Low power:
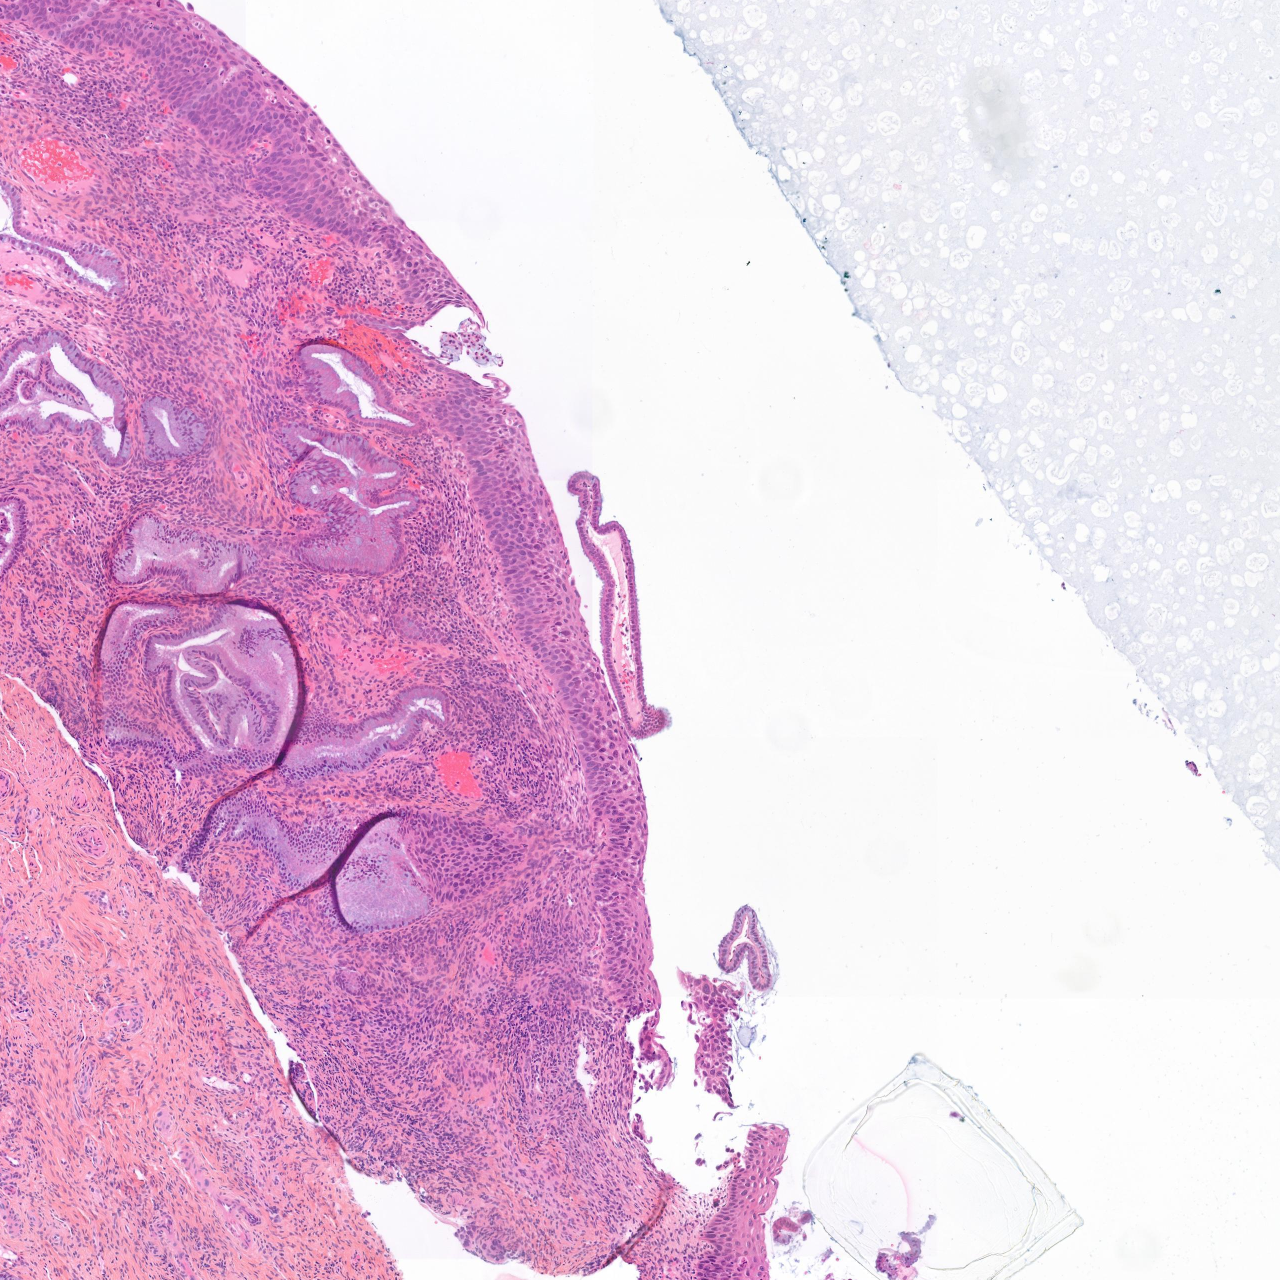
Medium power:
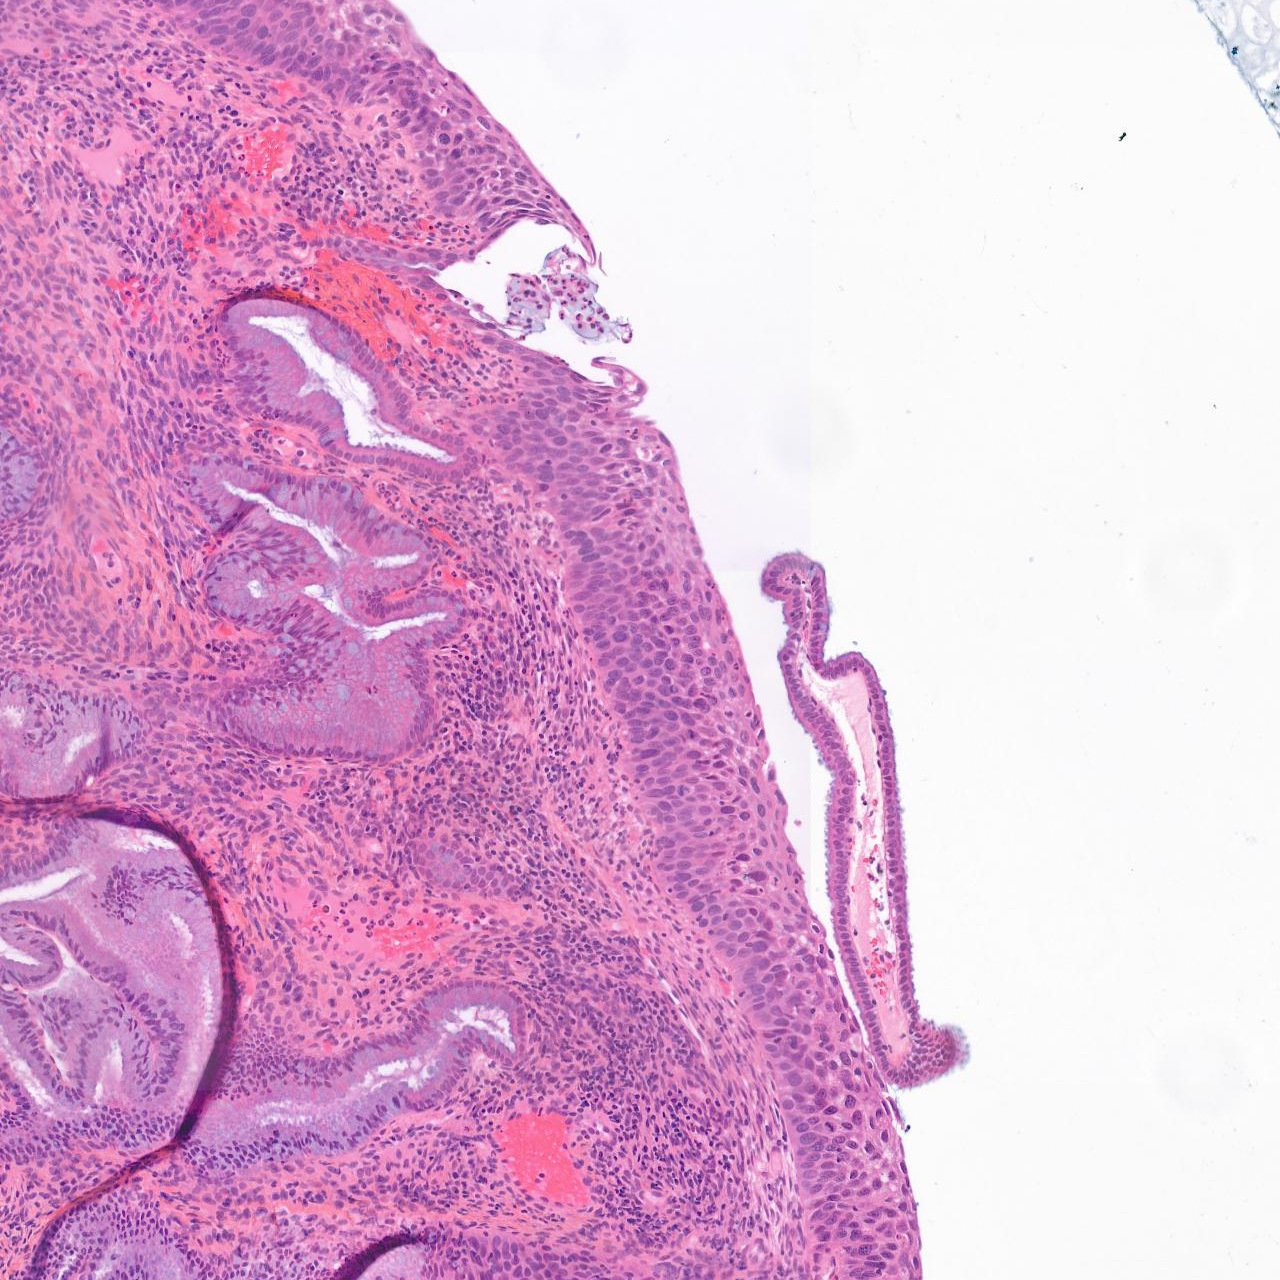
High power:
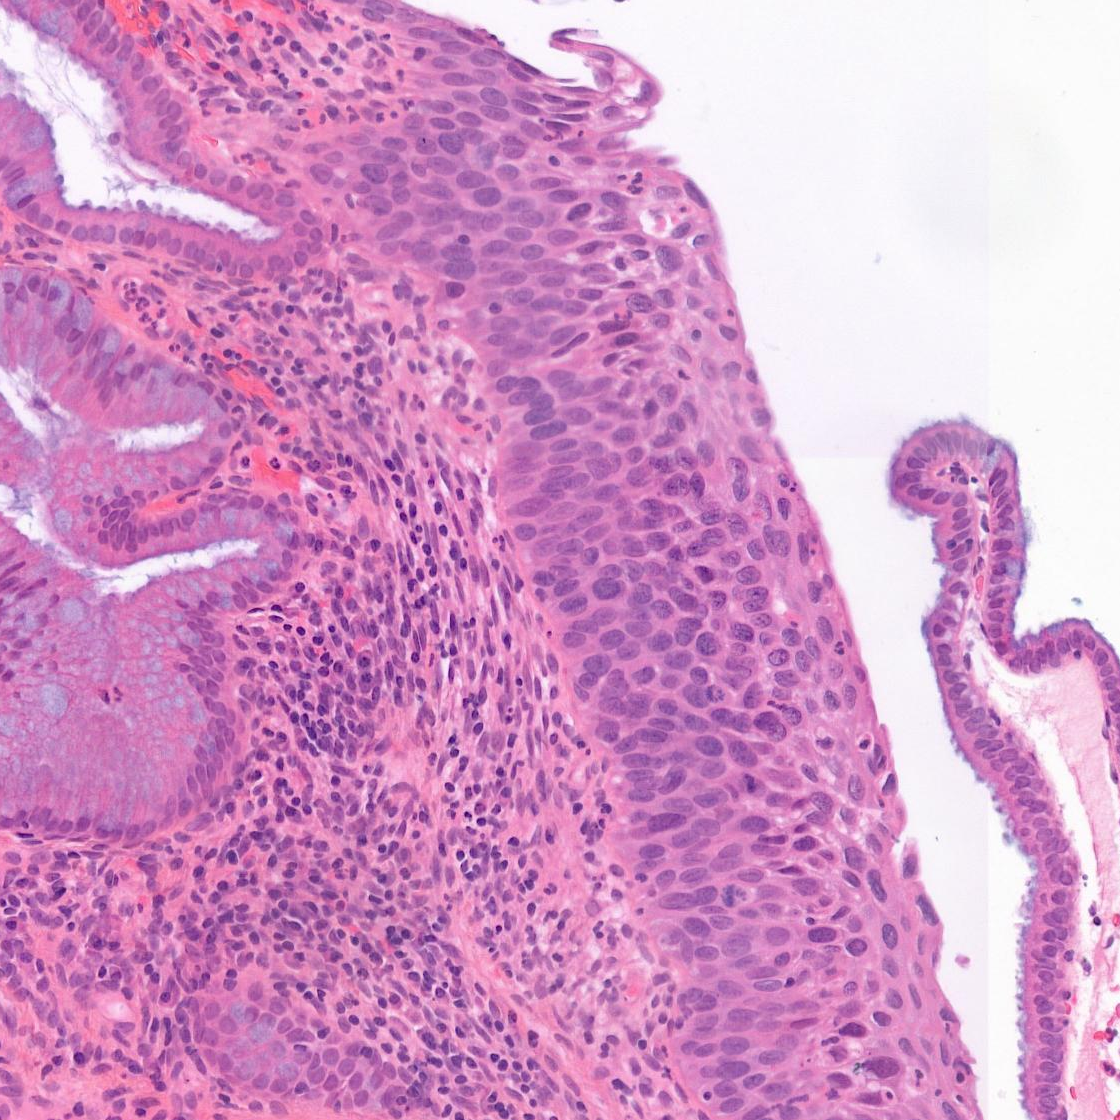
Biopsy of the uterine cervix.
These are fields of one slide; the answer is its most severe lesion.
HSIL (high-grade squamous intraepithelial lesion).